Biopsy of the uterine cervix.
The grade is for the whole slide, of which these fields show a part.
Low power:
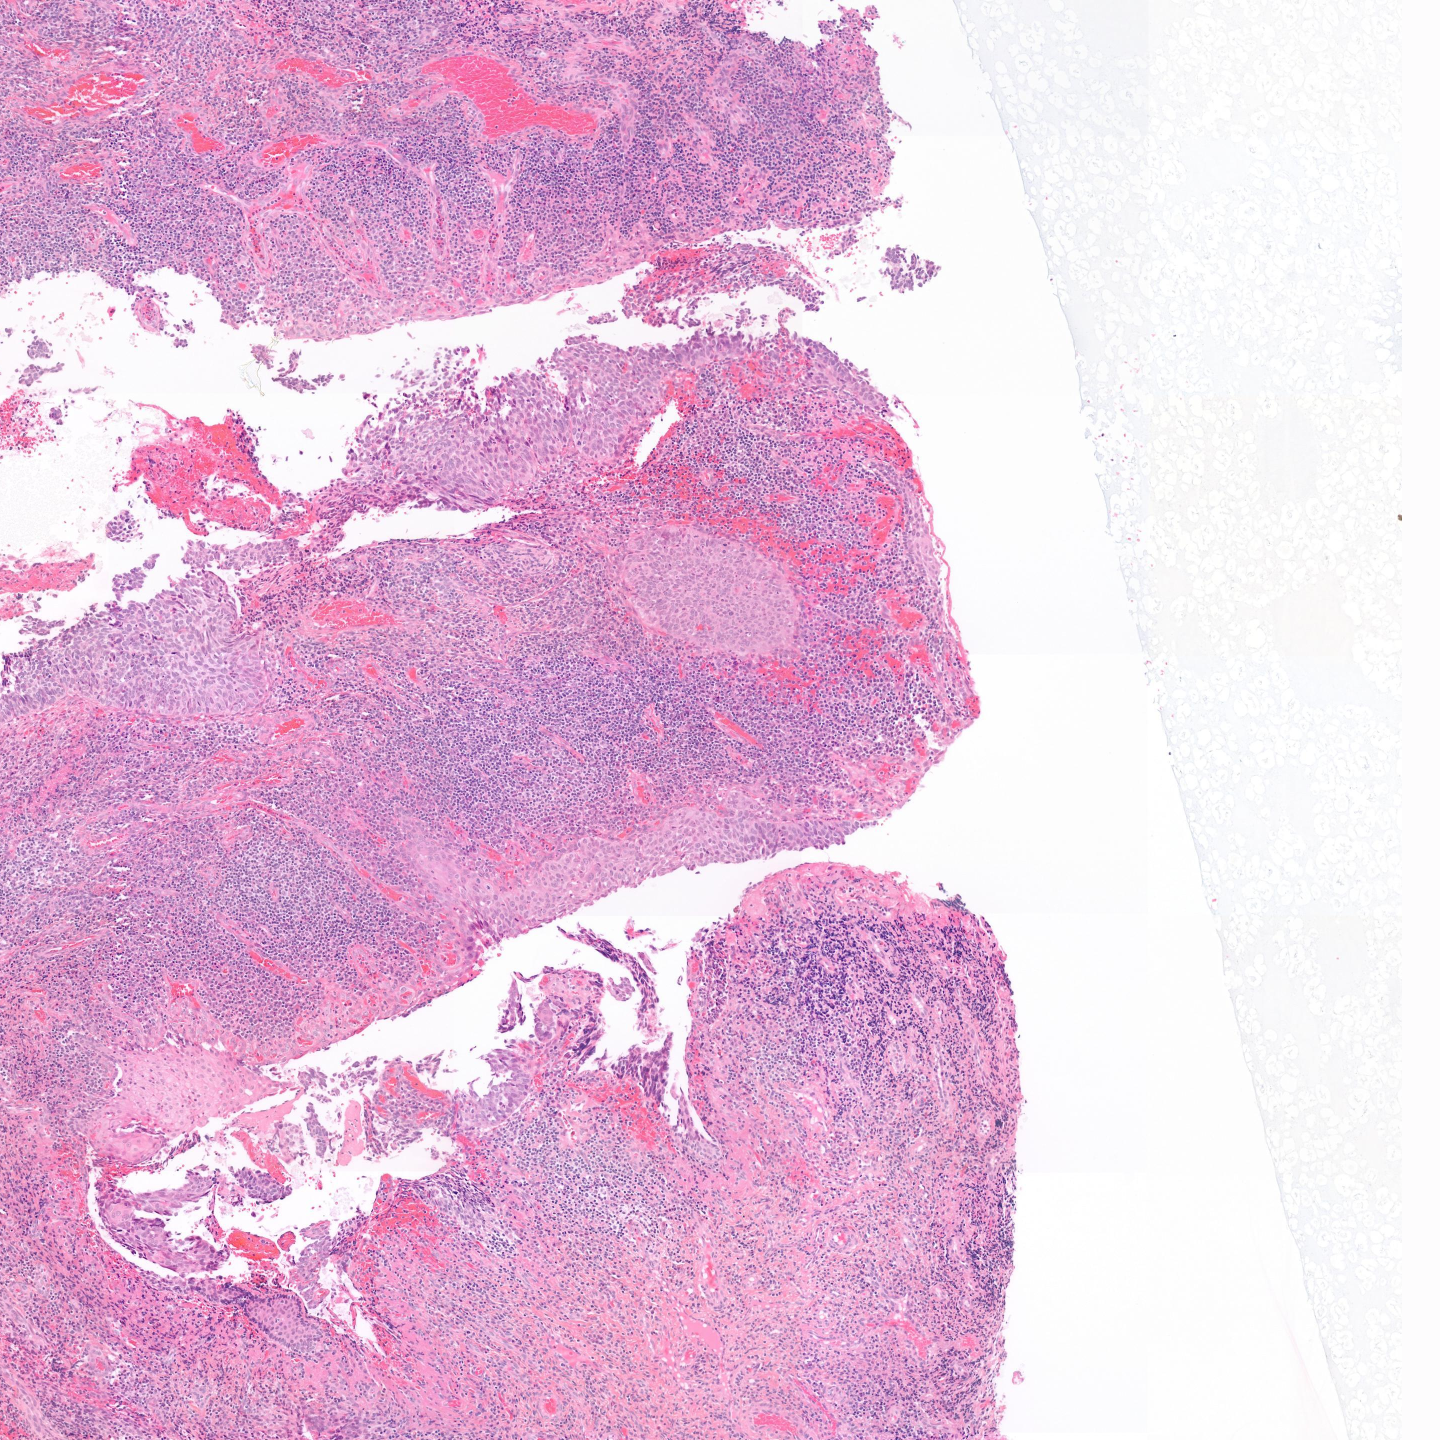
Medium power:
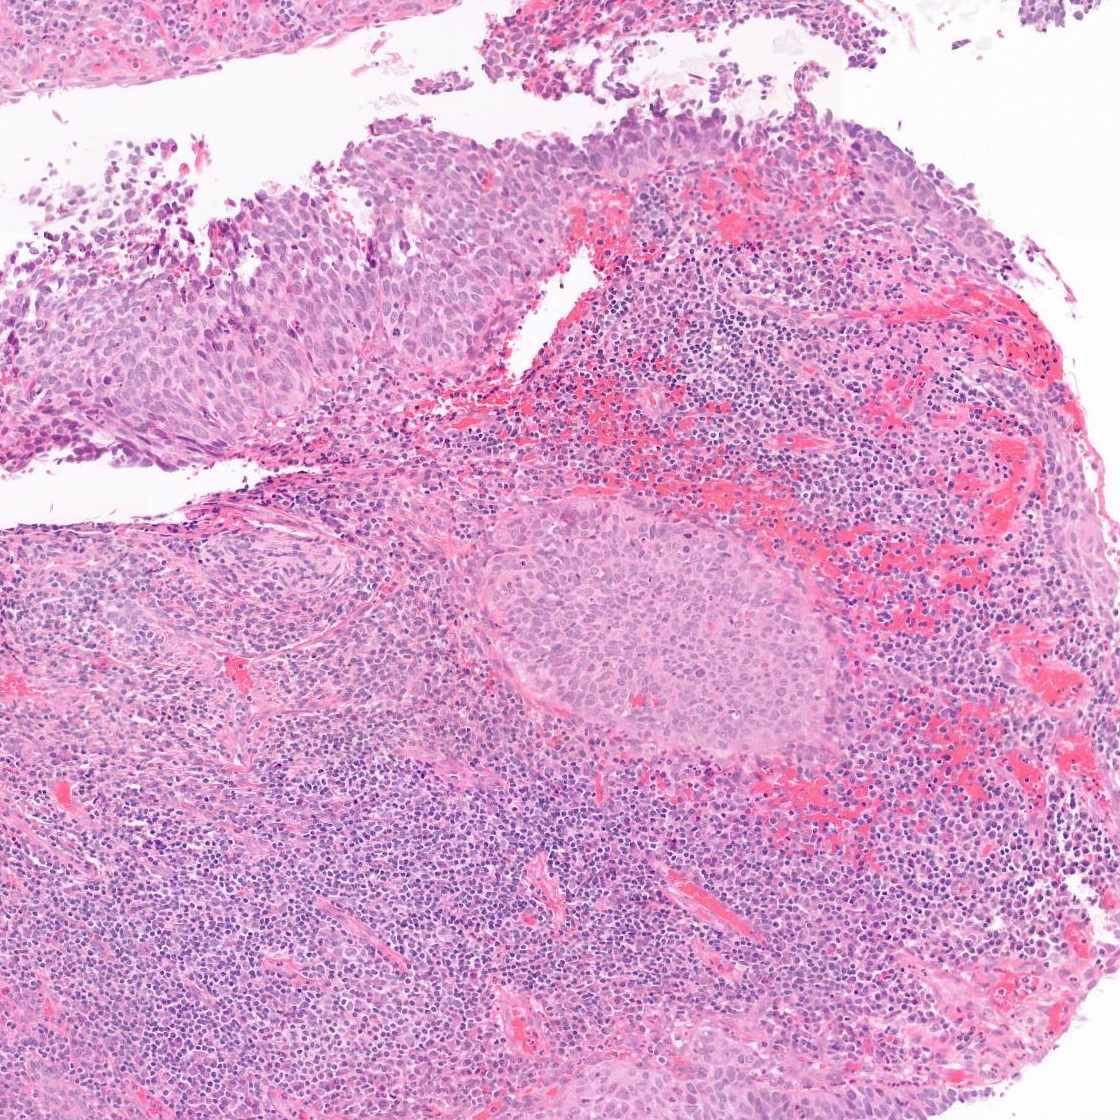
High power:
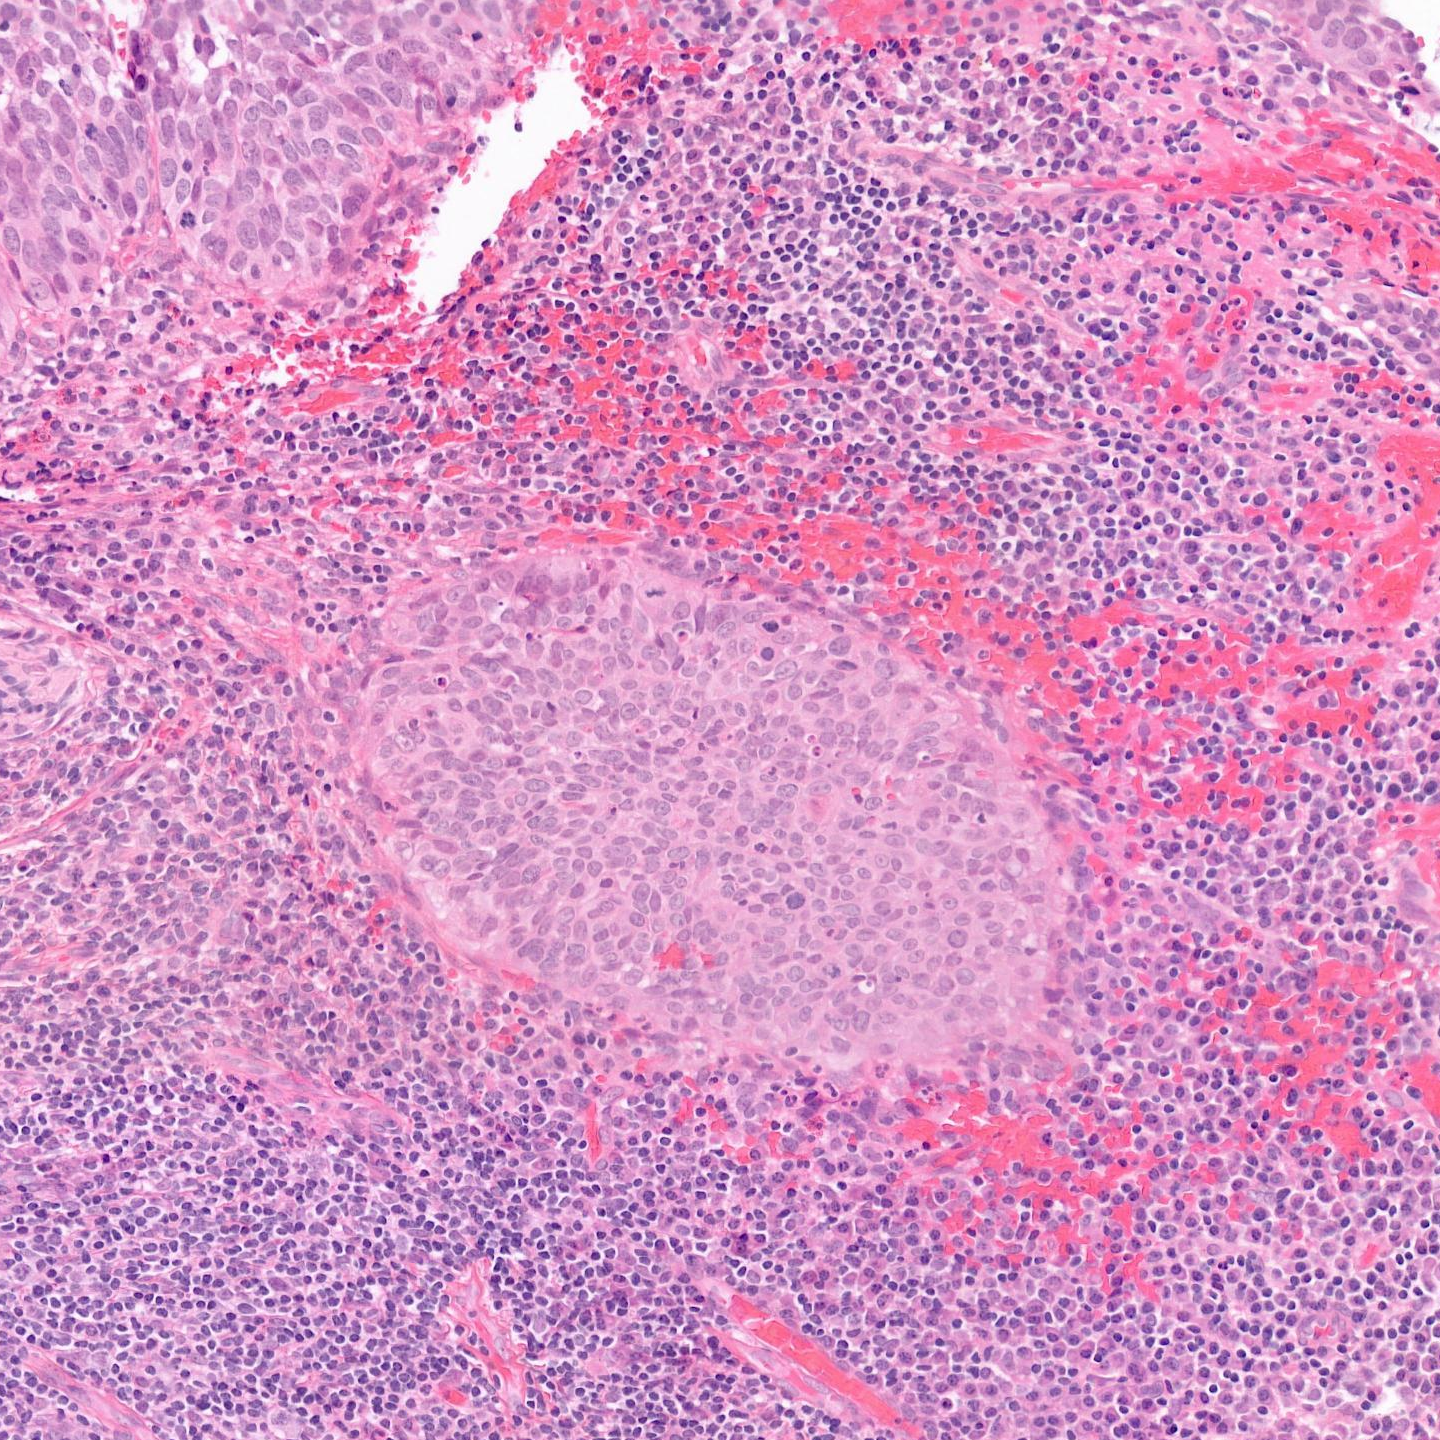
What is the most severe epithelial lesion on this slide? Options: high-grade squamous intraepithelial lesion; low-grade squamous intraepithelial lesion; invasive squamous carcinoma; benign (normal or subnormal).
Invasive squamous carcinoma.